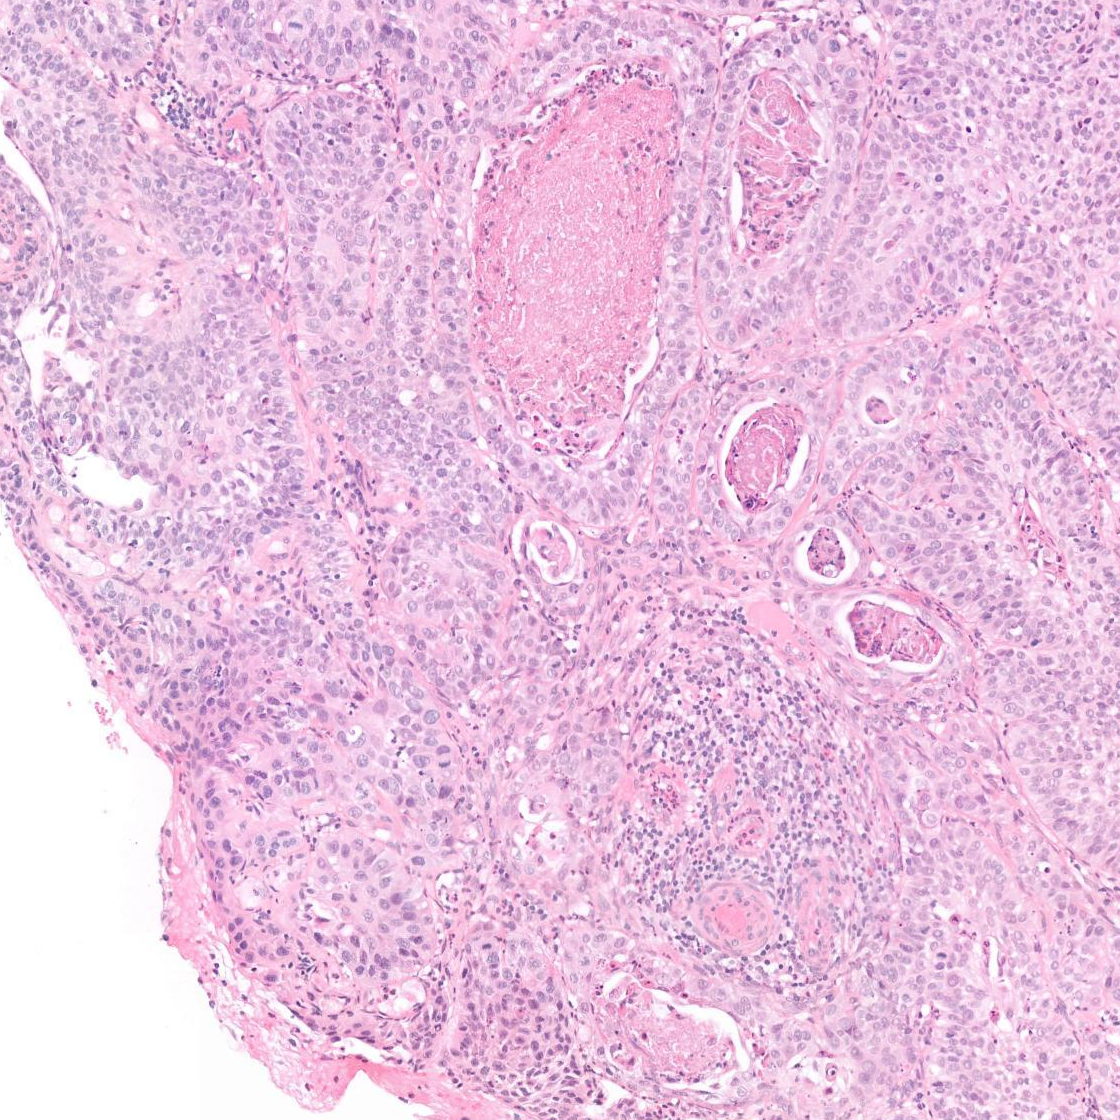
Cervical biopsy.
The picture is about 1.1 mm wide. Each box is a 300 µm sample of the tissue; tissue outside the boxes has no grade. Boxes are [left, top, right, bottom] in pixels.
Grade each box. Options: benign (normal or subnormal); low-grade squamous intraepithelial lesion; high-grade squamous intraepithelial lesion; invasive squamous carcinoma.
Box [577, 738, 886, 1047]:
Invasive squamous carcinoma.
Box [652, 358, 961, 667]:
Invasive squamous carcinoma.
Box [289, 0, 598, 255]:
Invasive squamous carcinoma.